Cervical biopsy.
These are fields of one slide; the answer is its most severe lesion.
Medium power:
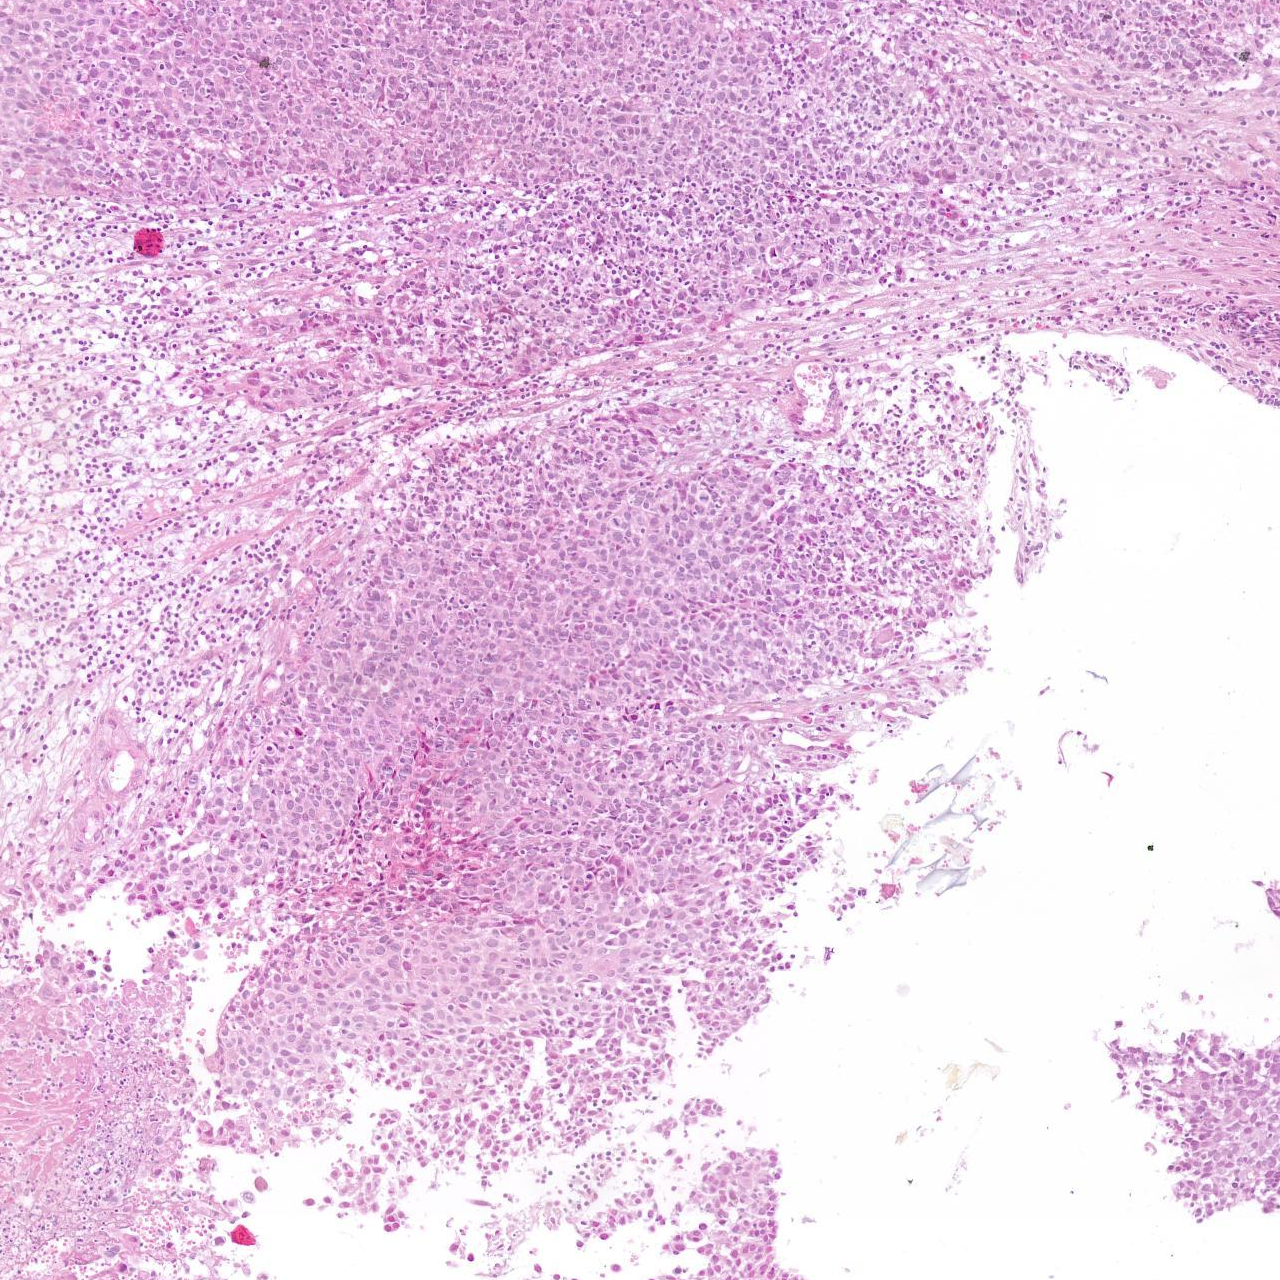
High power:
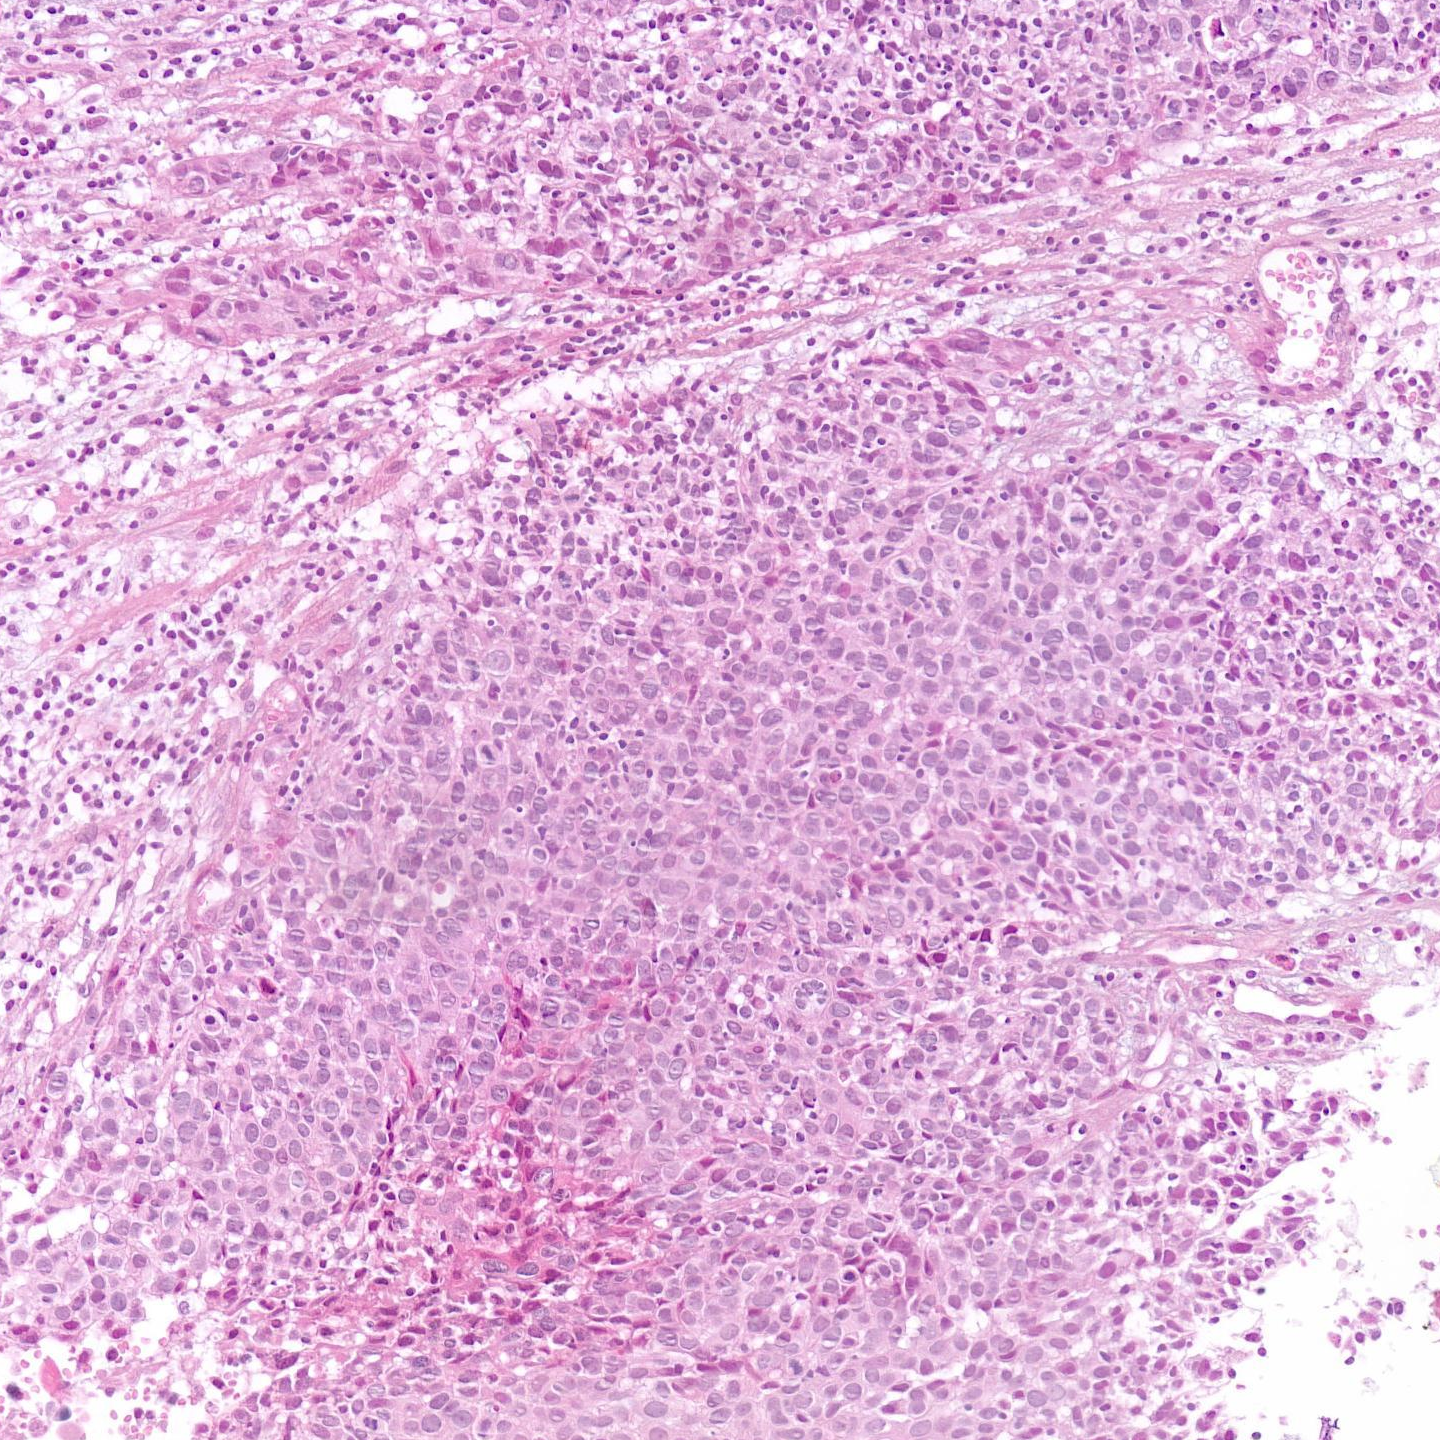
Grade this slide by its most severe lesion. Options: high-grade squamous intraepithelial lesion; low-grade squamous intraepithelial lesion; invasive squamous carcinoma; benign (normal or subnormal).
Invasive squamous carcinoma.